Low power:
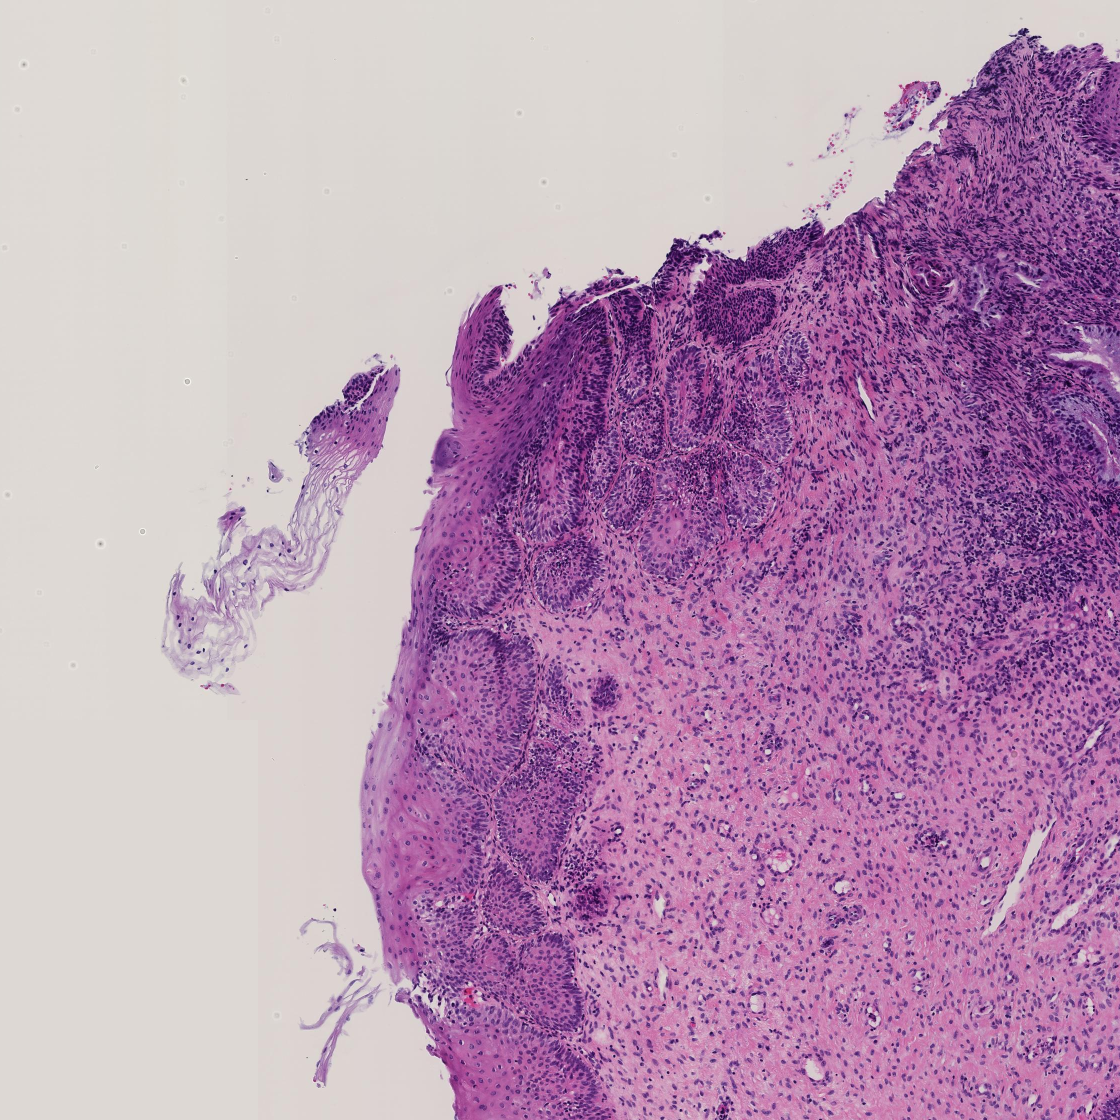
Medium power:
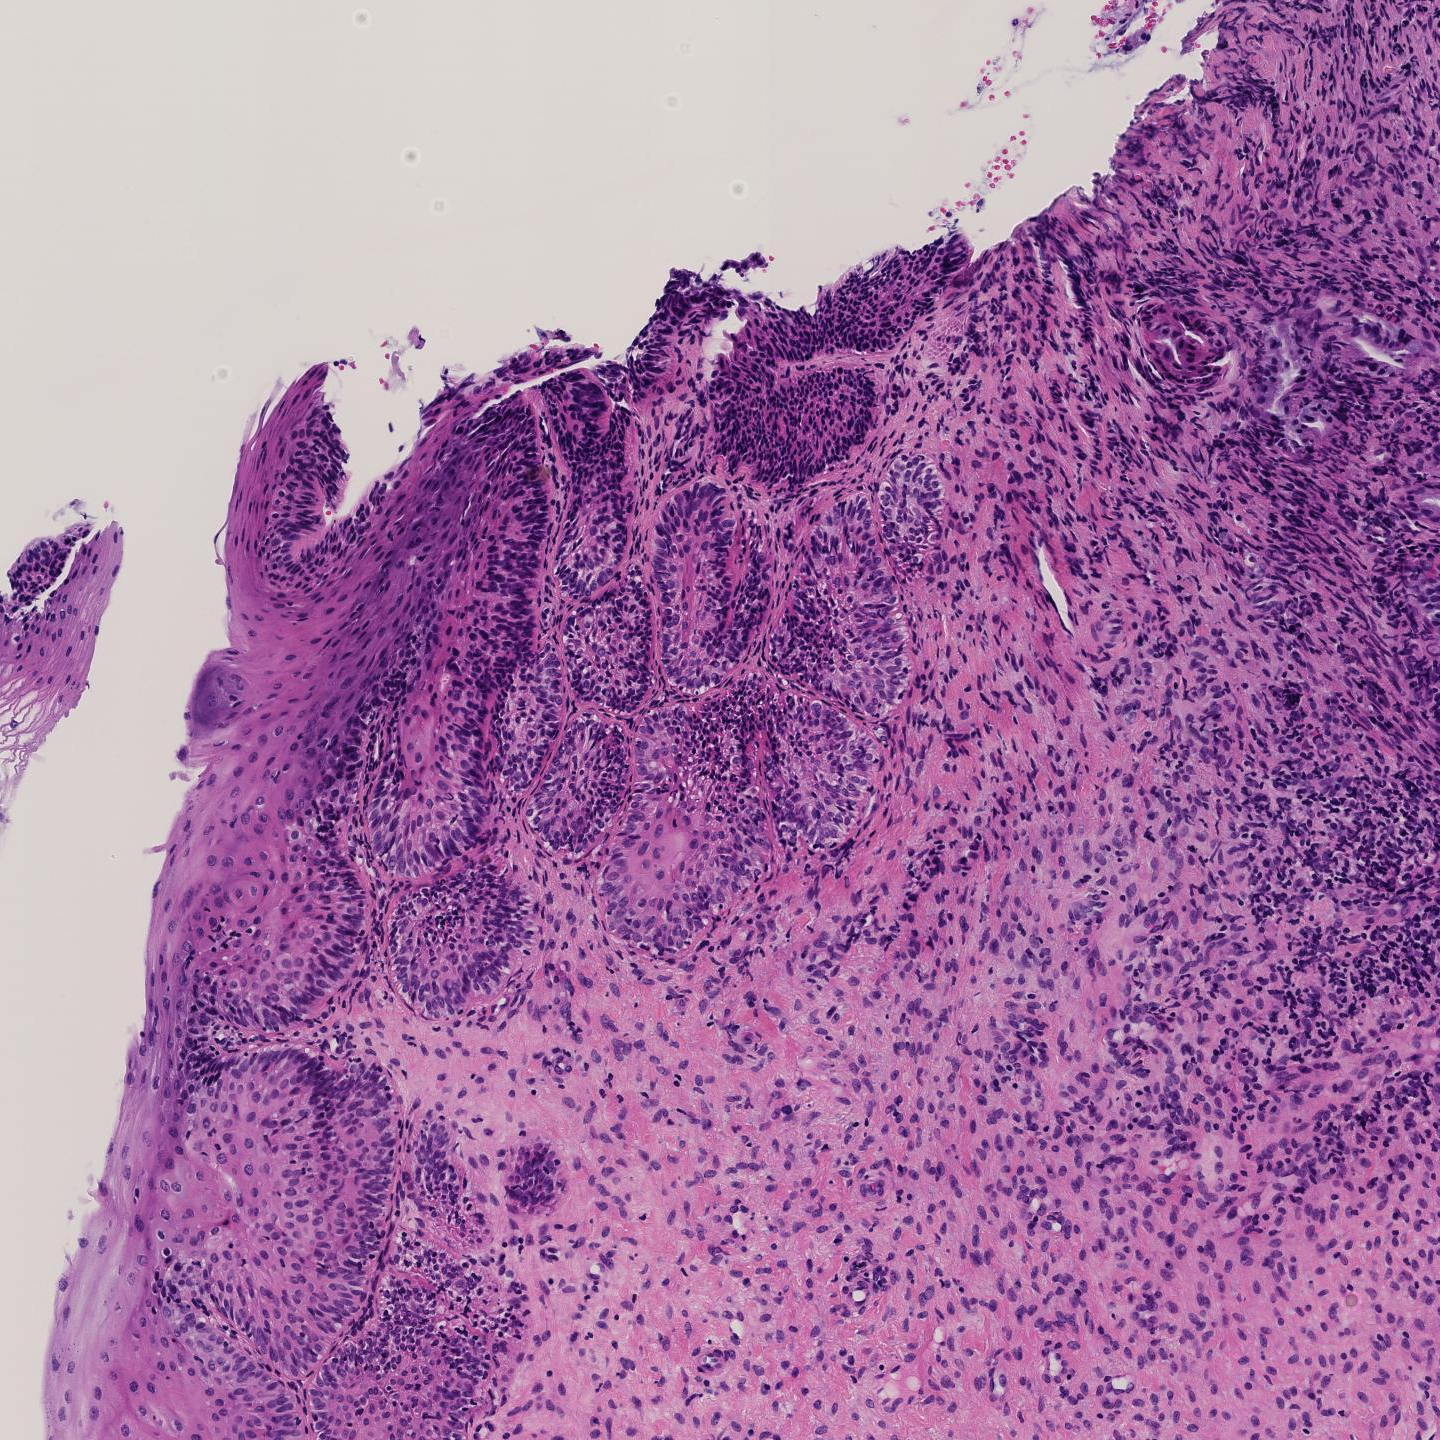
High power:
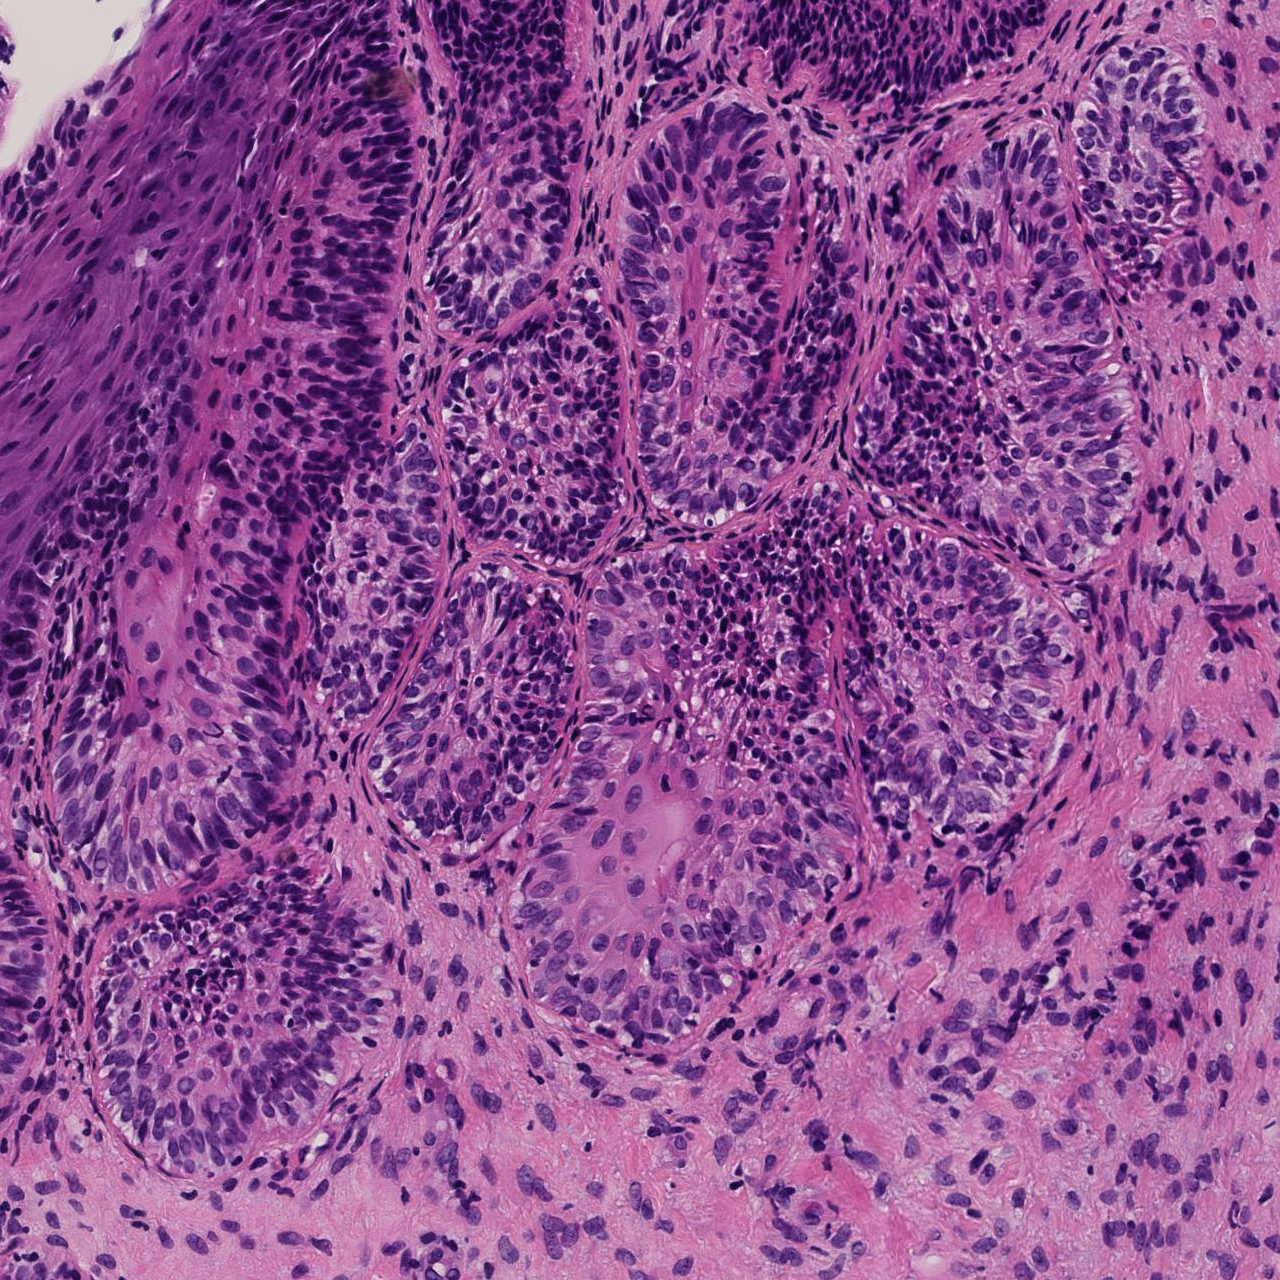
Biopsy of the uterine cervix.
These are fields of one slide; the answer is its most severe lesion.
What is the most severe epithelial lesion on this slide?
Most severe finding on the slide: benign.